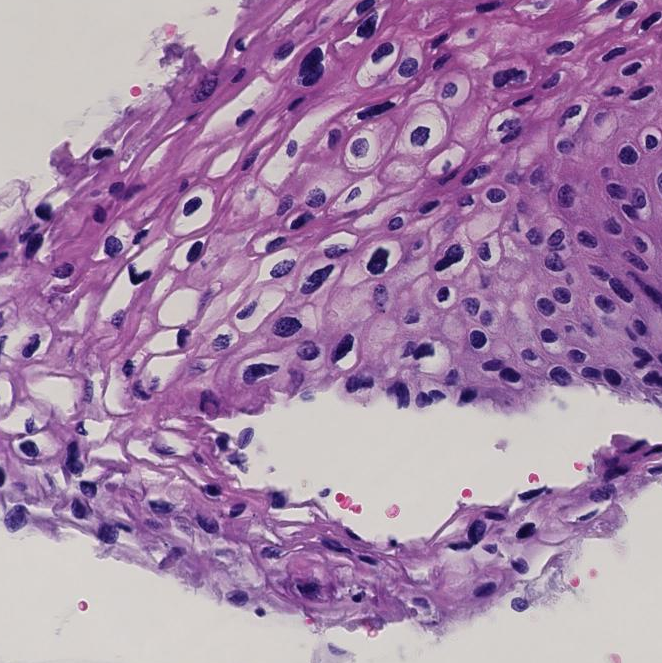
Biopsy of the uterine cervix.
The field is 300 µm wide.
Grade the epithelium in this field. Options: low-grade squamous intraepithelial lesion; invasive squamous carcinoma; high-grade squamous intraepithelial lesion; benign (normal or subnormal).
Low-grade squamous intraepithelial lesion.